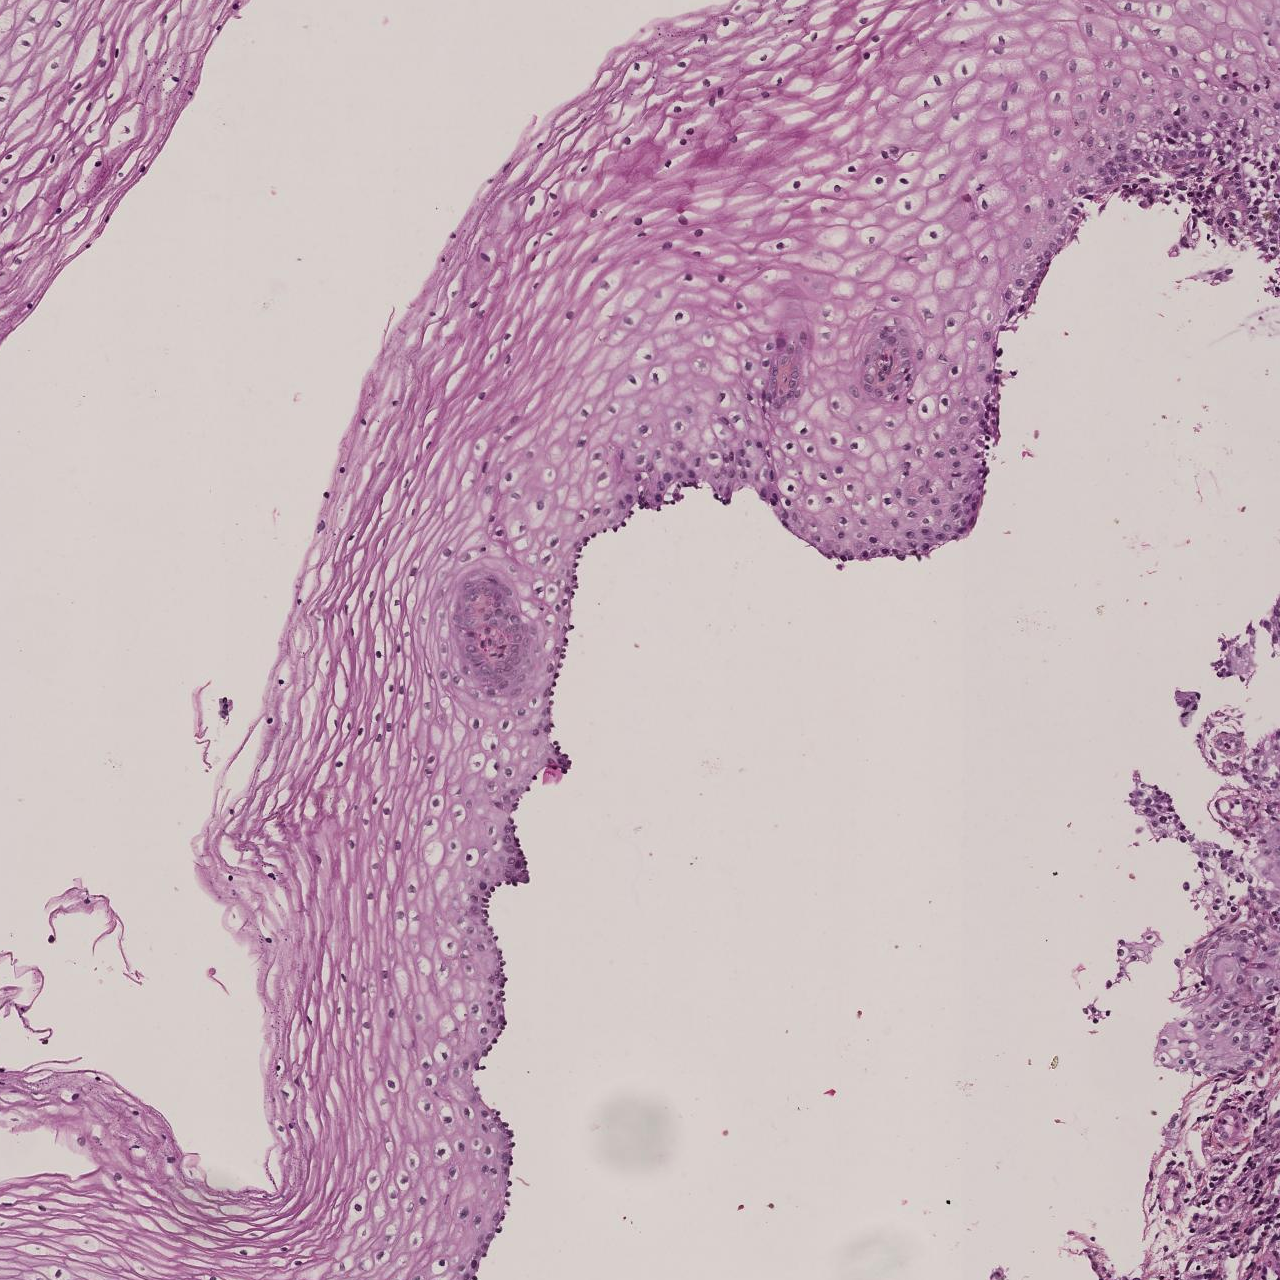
Biopsy of the uterine cervix.
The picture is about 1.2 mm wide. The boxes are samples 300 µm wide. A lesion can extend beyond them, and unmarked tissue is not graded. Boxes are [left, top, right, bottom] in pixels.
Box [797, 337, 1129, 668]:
Benign (normal or subnormal).
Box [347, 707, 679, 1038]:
Benign (normal or subnormal).